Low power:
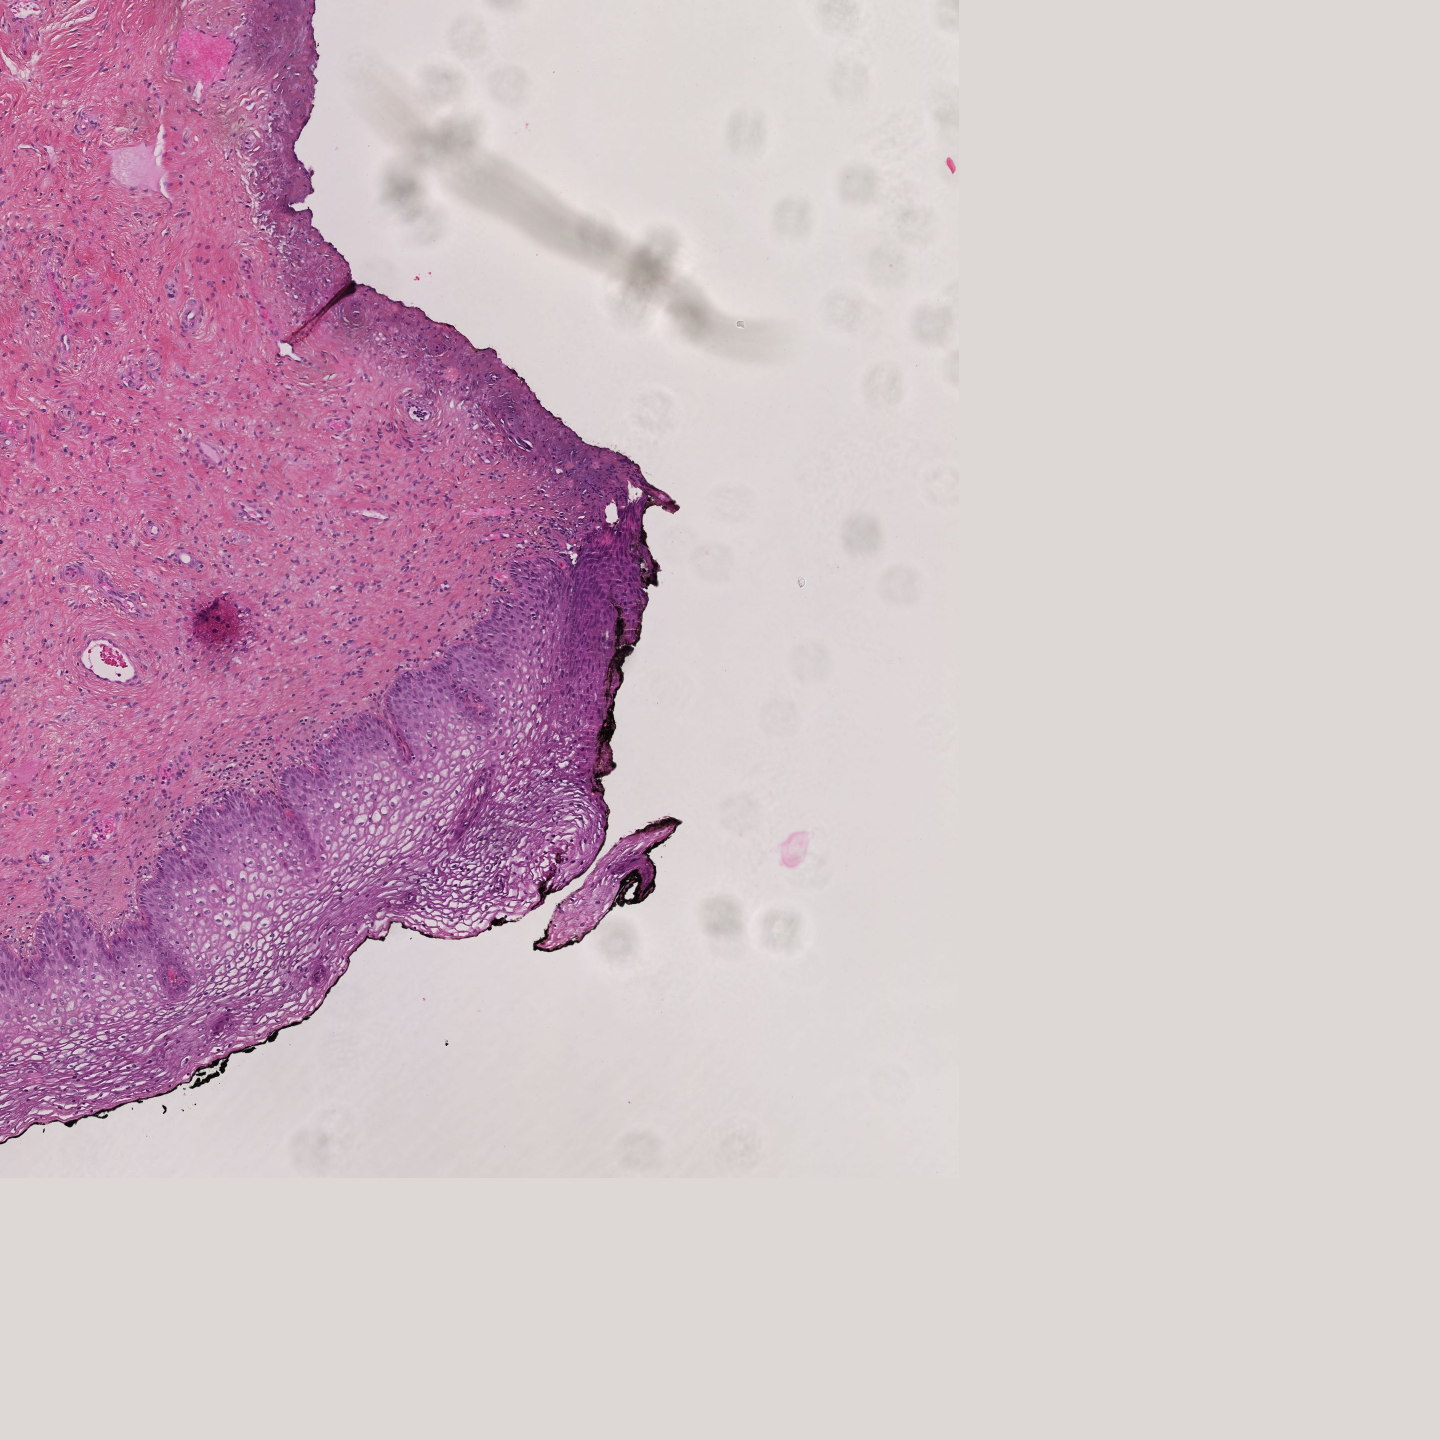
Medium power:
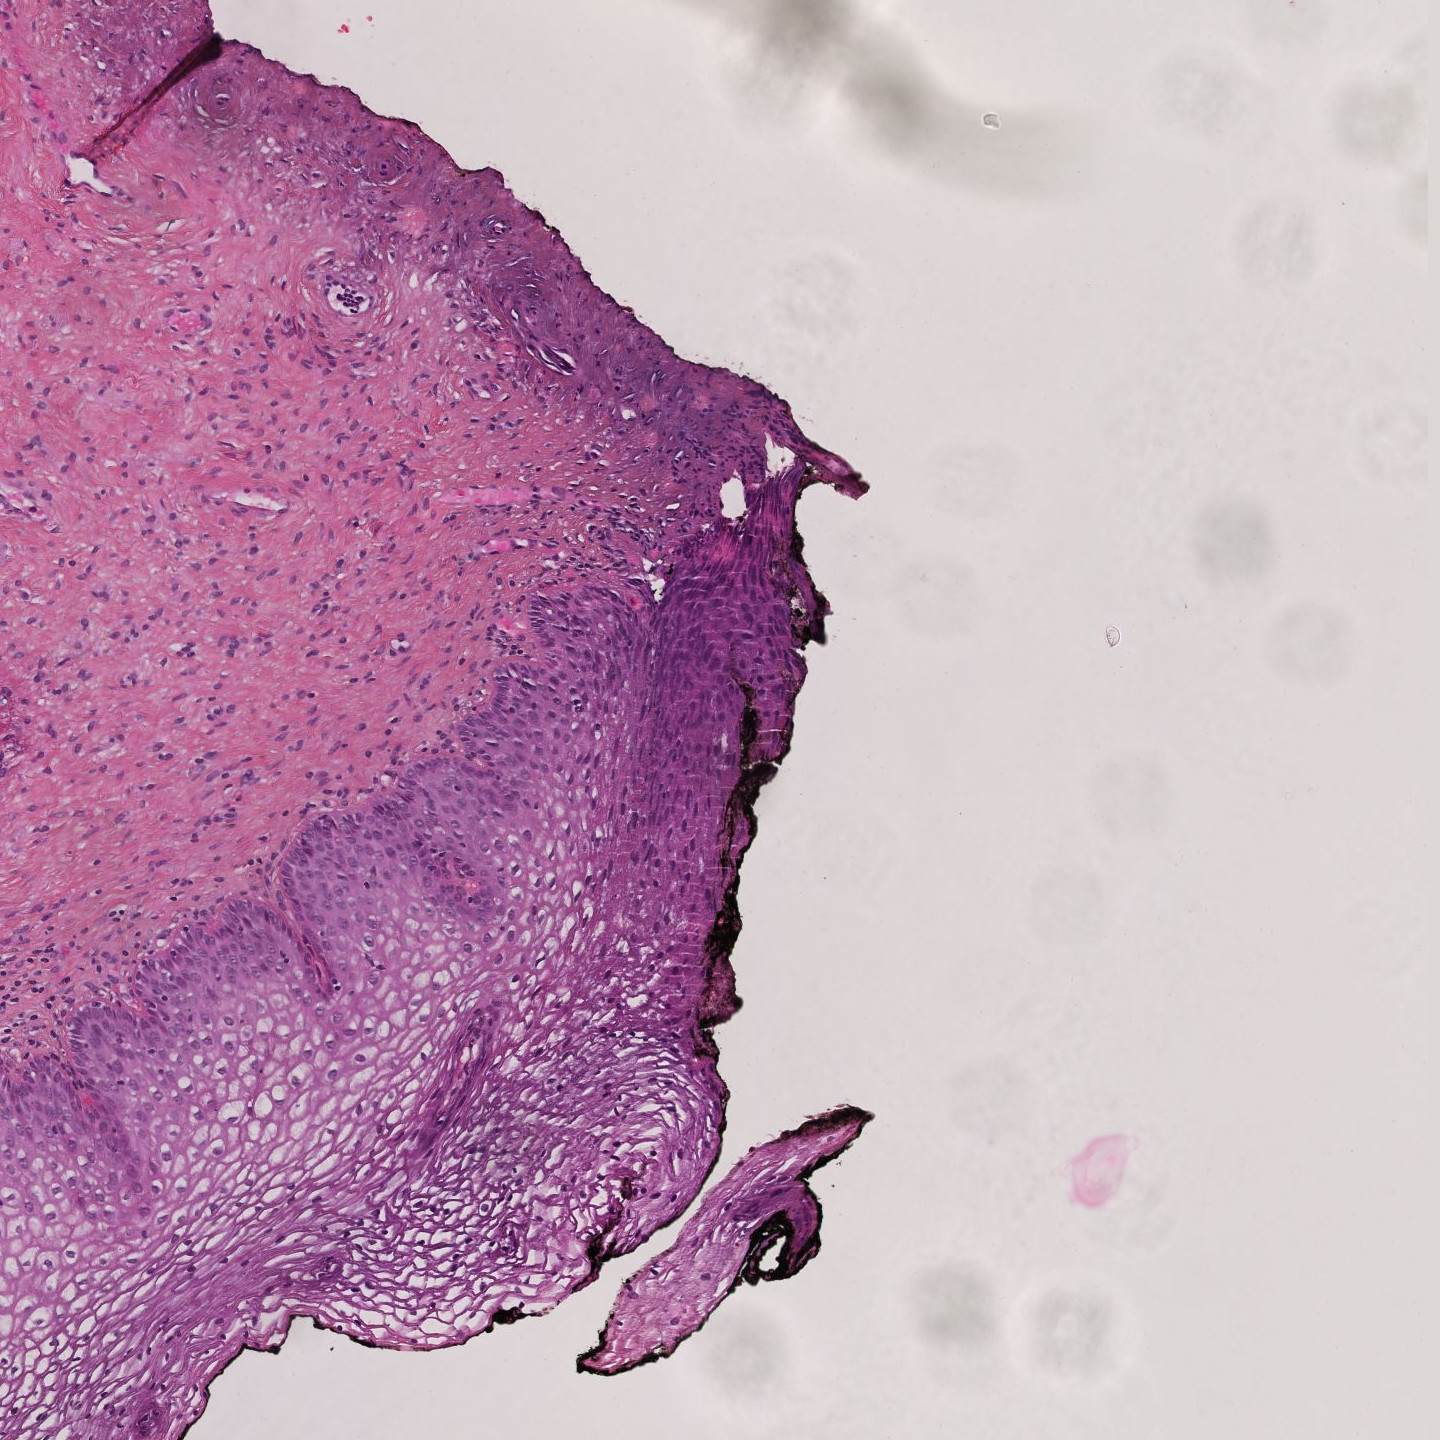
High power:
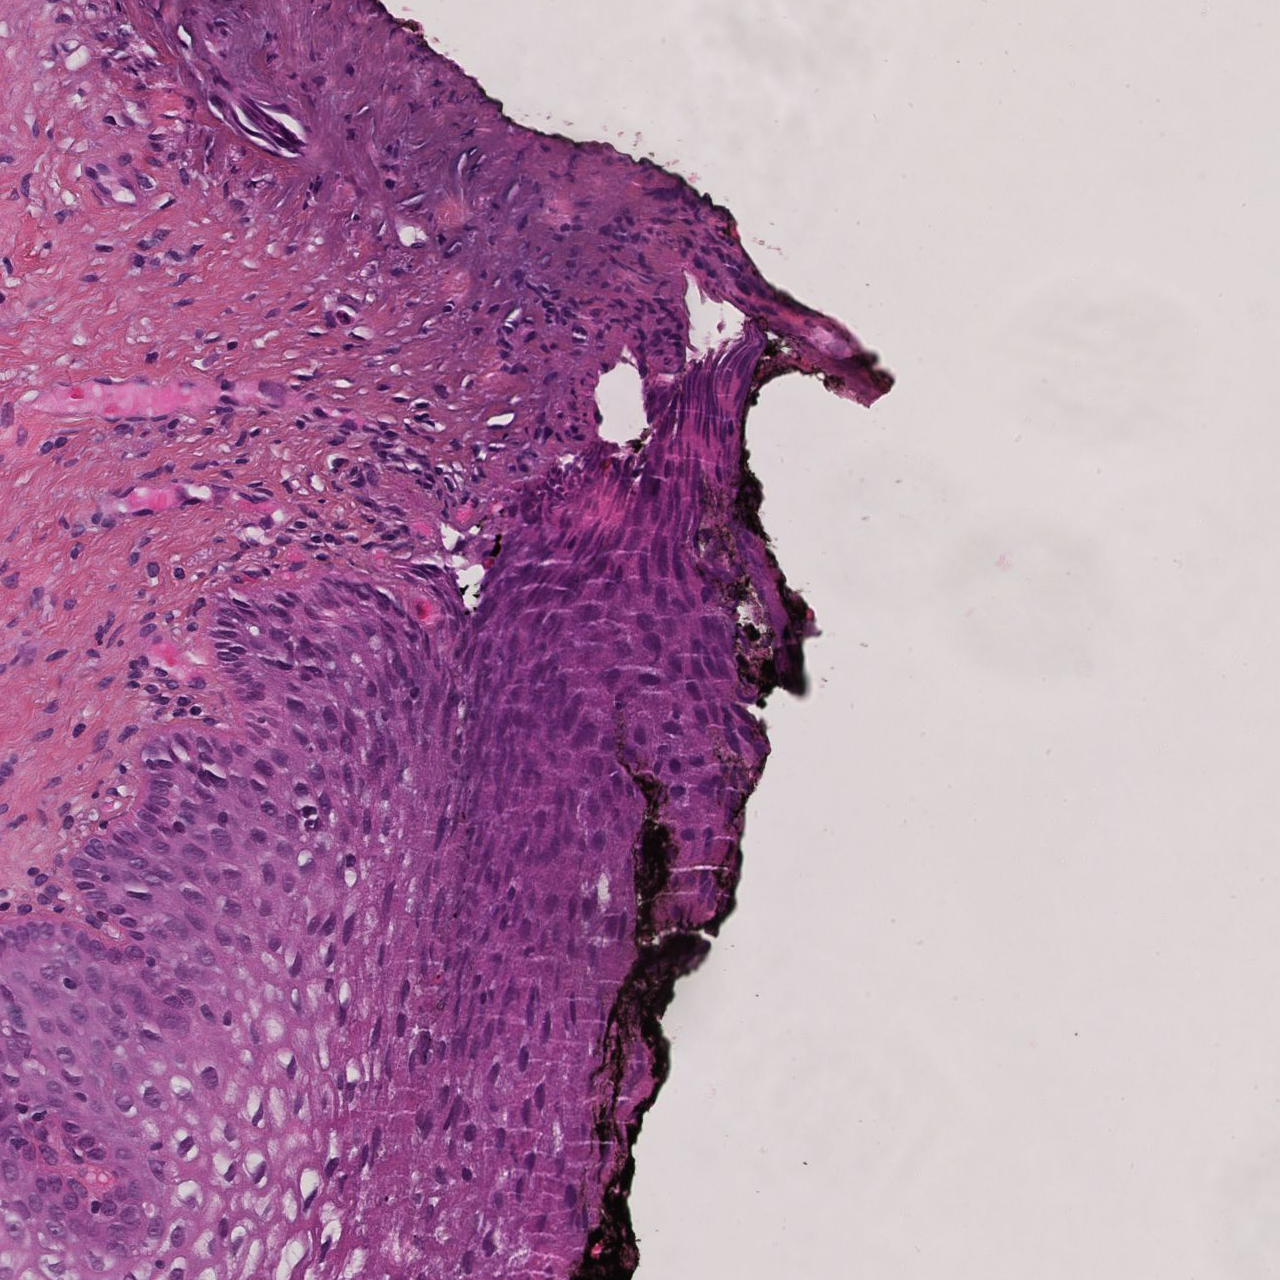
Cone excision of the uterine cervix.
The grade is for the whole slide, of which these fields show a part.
Benign (normal or subnormal).